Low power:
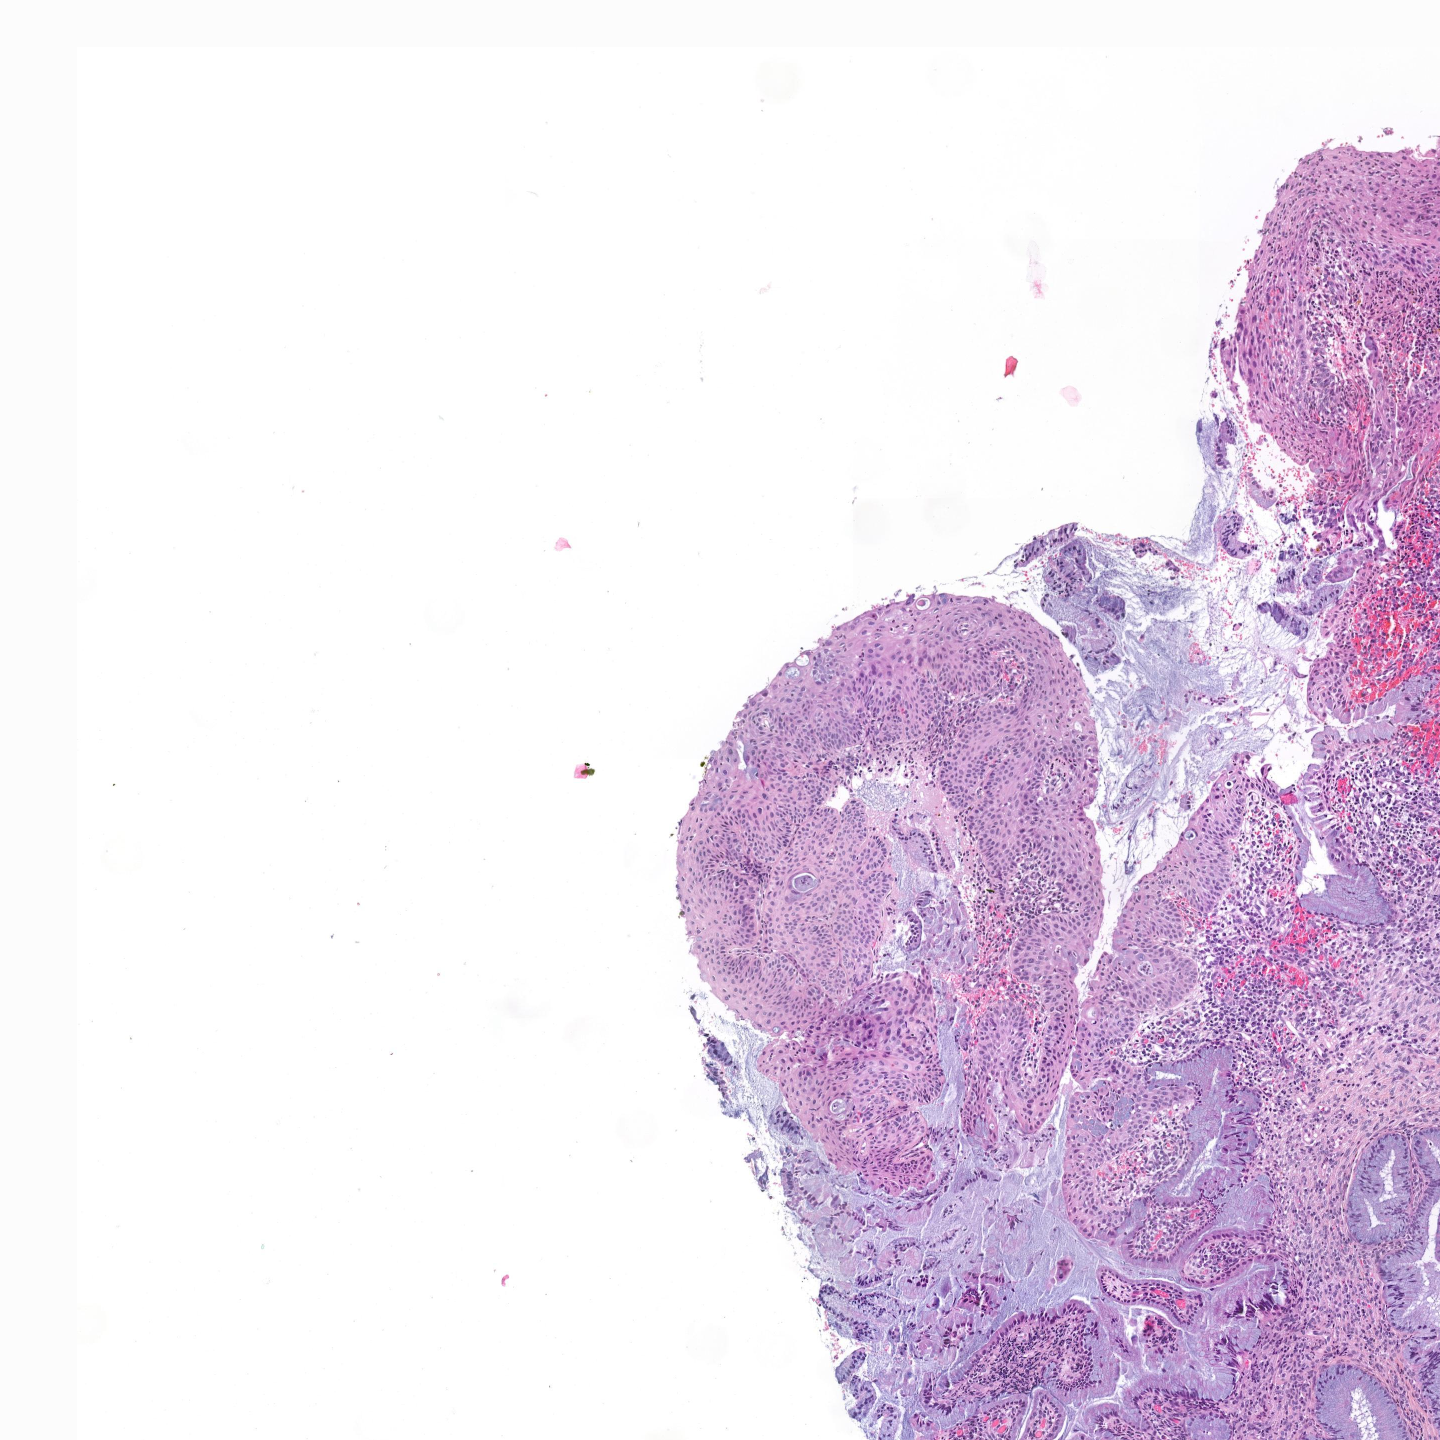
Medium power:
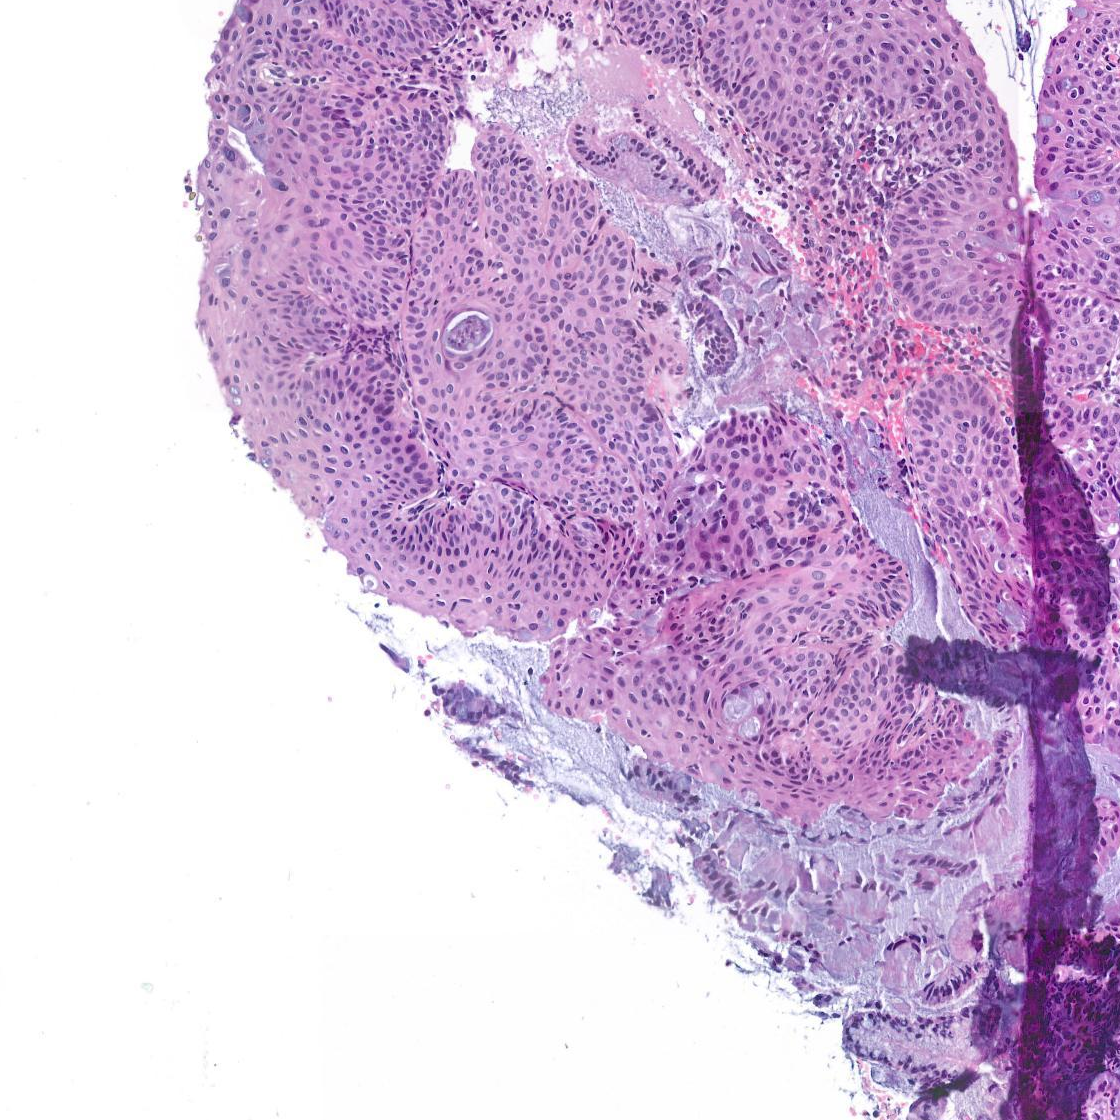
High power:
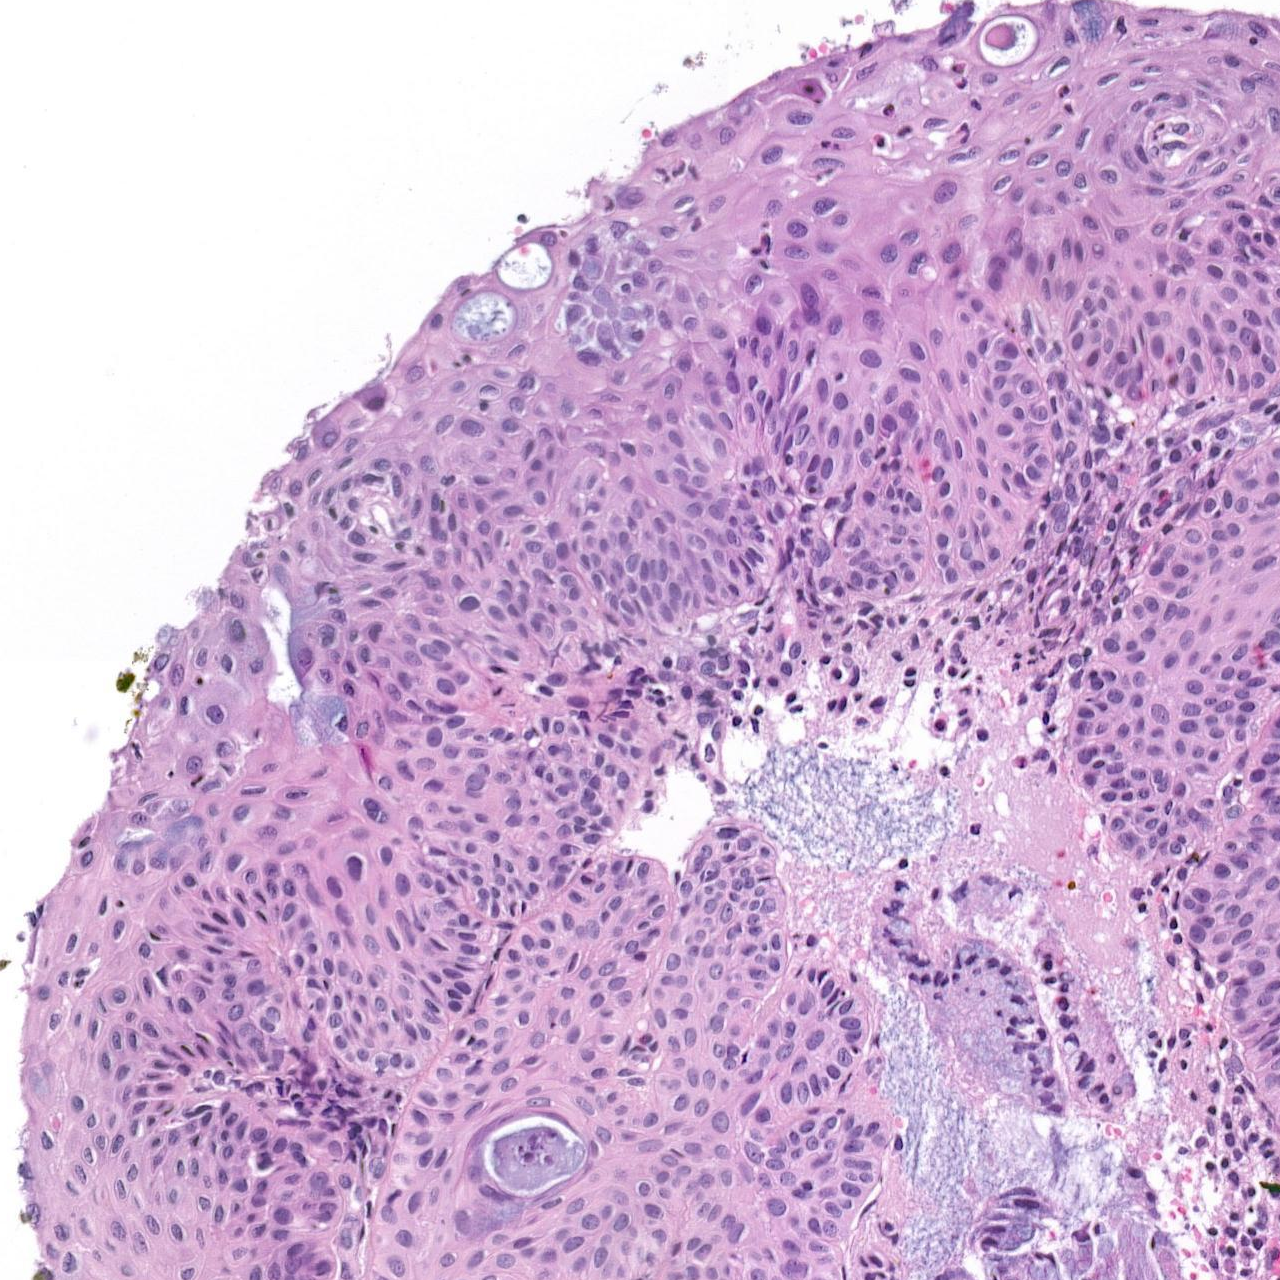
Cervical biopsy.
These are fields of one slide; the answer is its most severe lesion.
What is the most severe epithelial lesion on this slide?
Slide grade: benign.